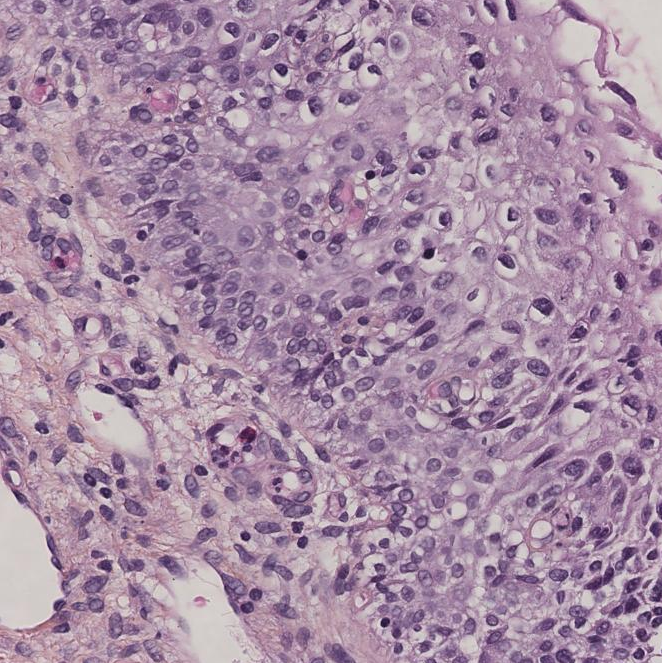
Biopsy of the uterine cervix.
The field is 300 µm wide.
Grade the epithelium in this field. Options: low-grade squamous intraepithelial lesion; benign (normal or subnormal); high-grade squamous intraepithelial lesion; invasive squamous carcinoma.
Low-grade squamous intraepithelial lesion.